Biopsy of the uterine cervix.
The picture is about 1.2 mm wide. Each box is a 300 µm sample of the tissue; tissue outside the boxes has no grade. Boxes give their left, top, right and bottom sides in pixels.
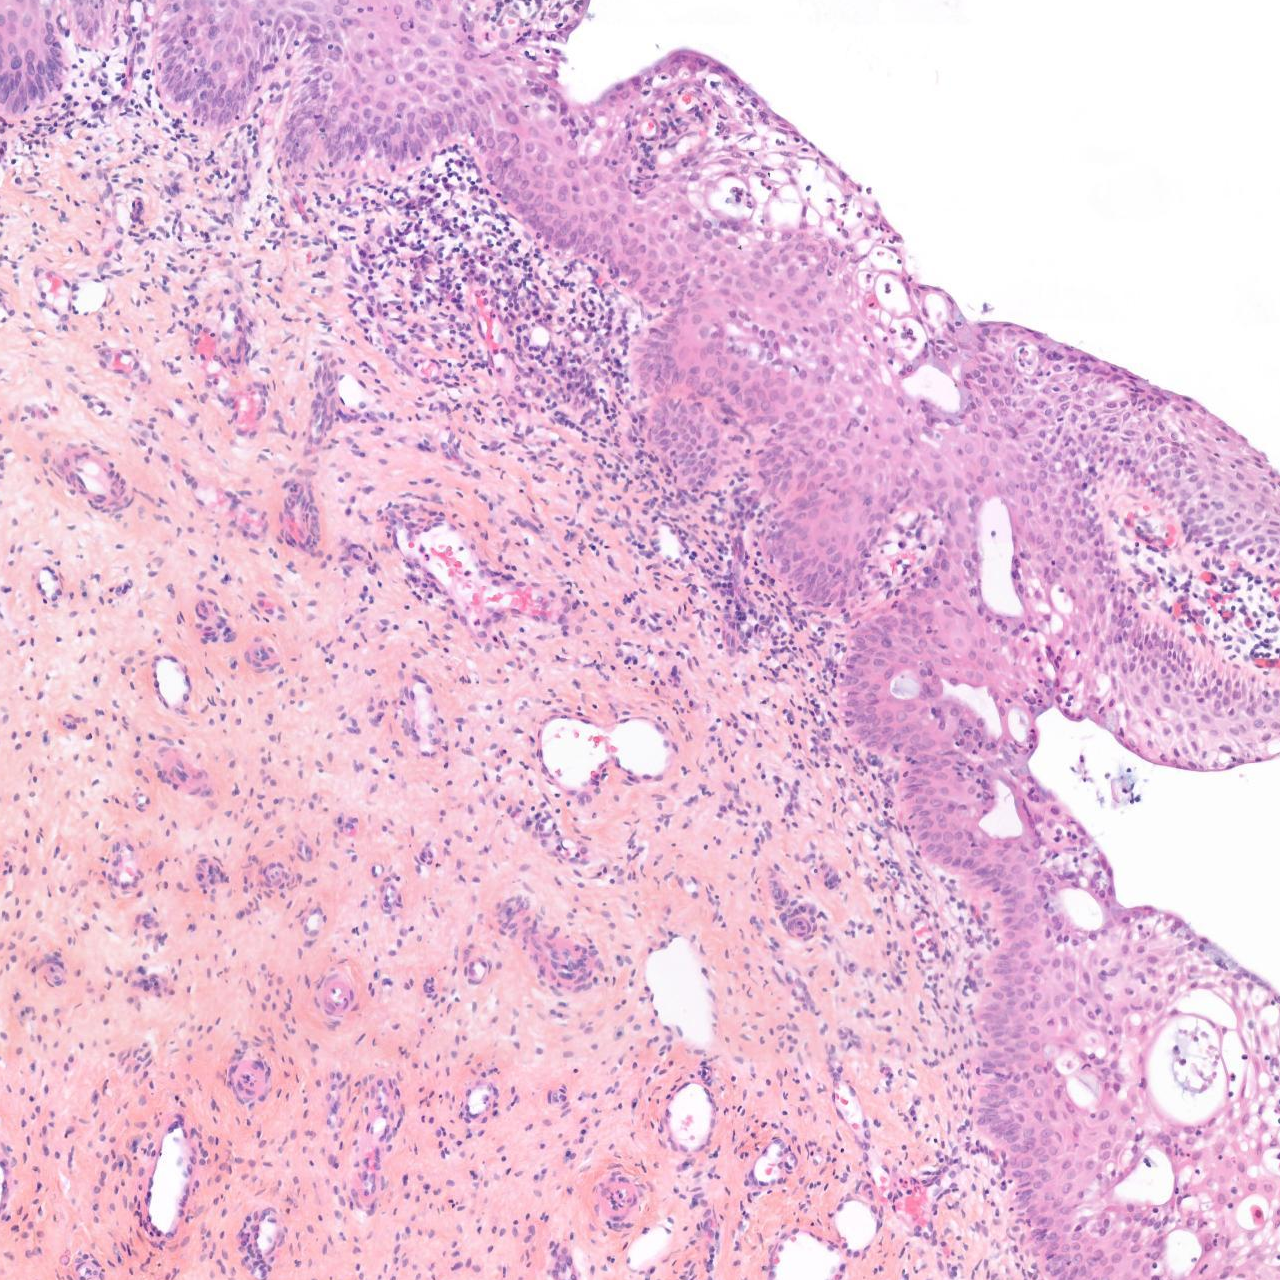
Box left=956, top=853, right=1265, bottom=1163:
Benign (normal or subnormal).
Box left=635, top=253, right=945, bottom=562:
Benign (normal or subnormal).